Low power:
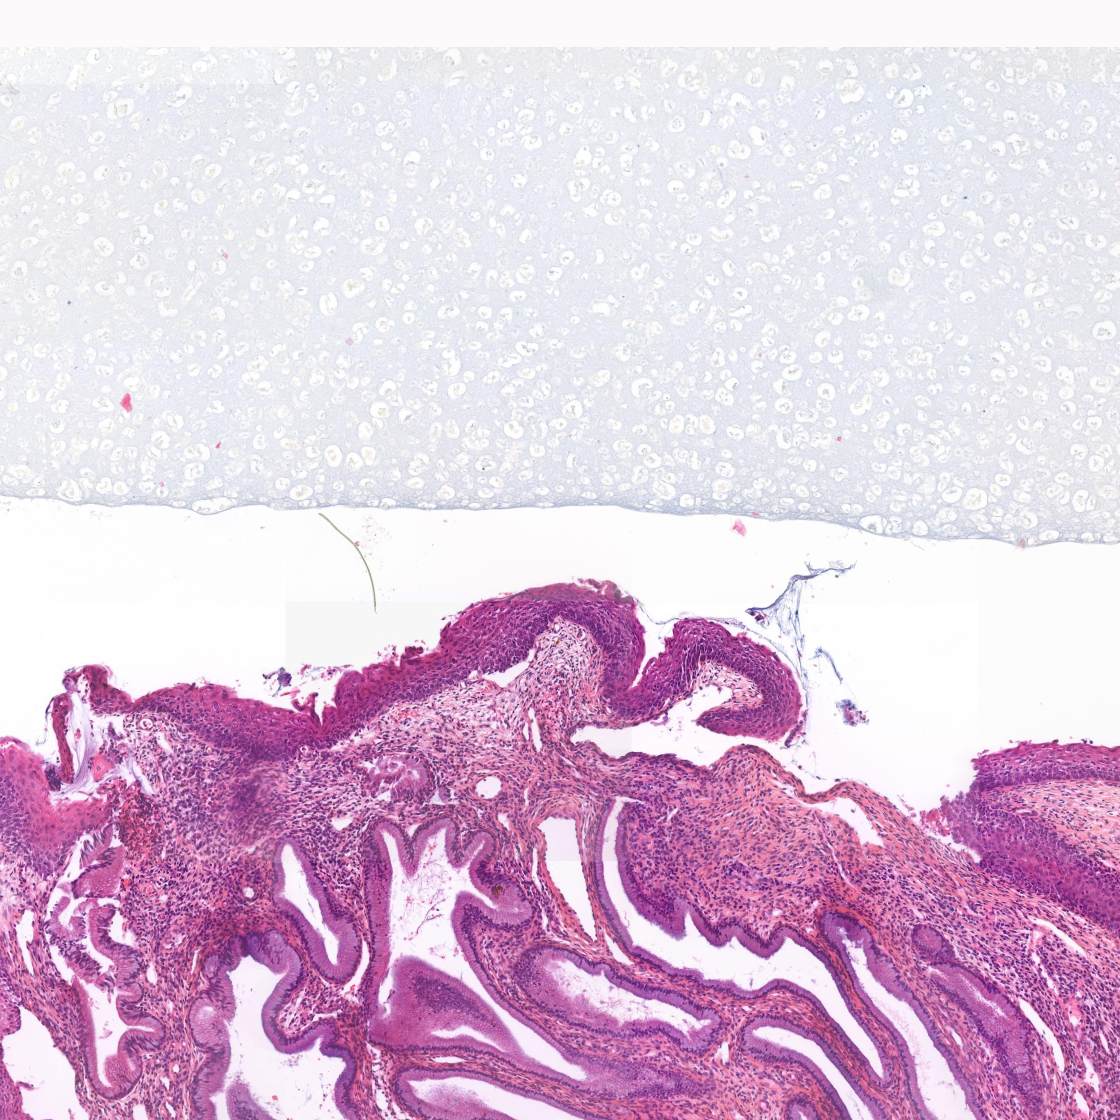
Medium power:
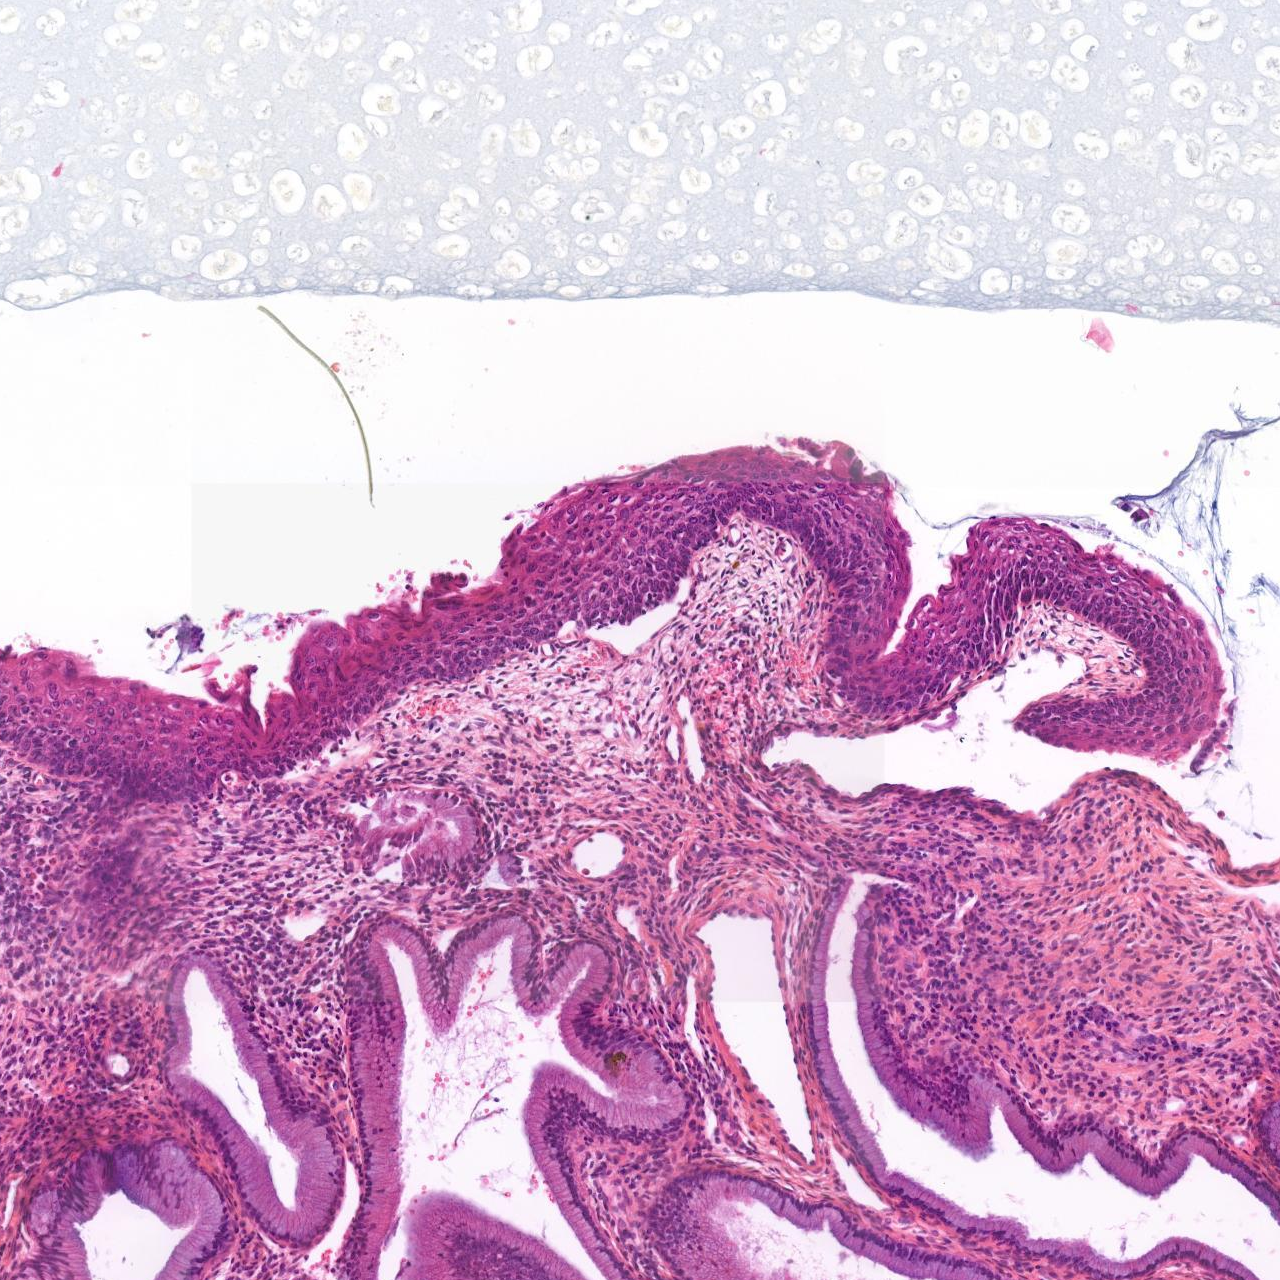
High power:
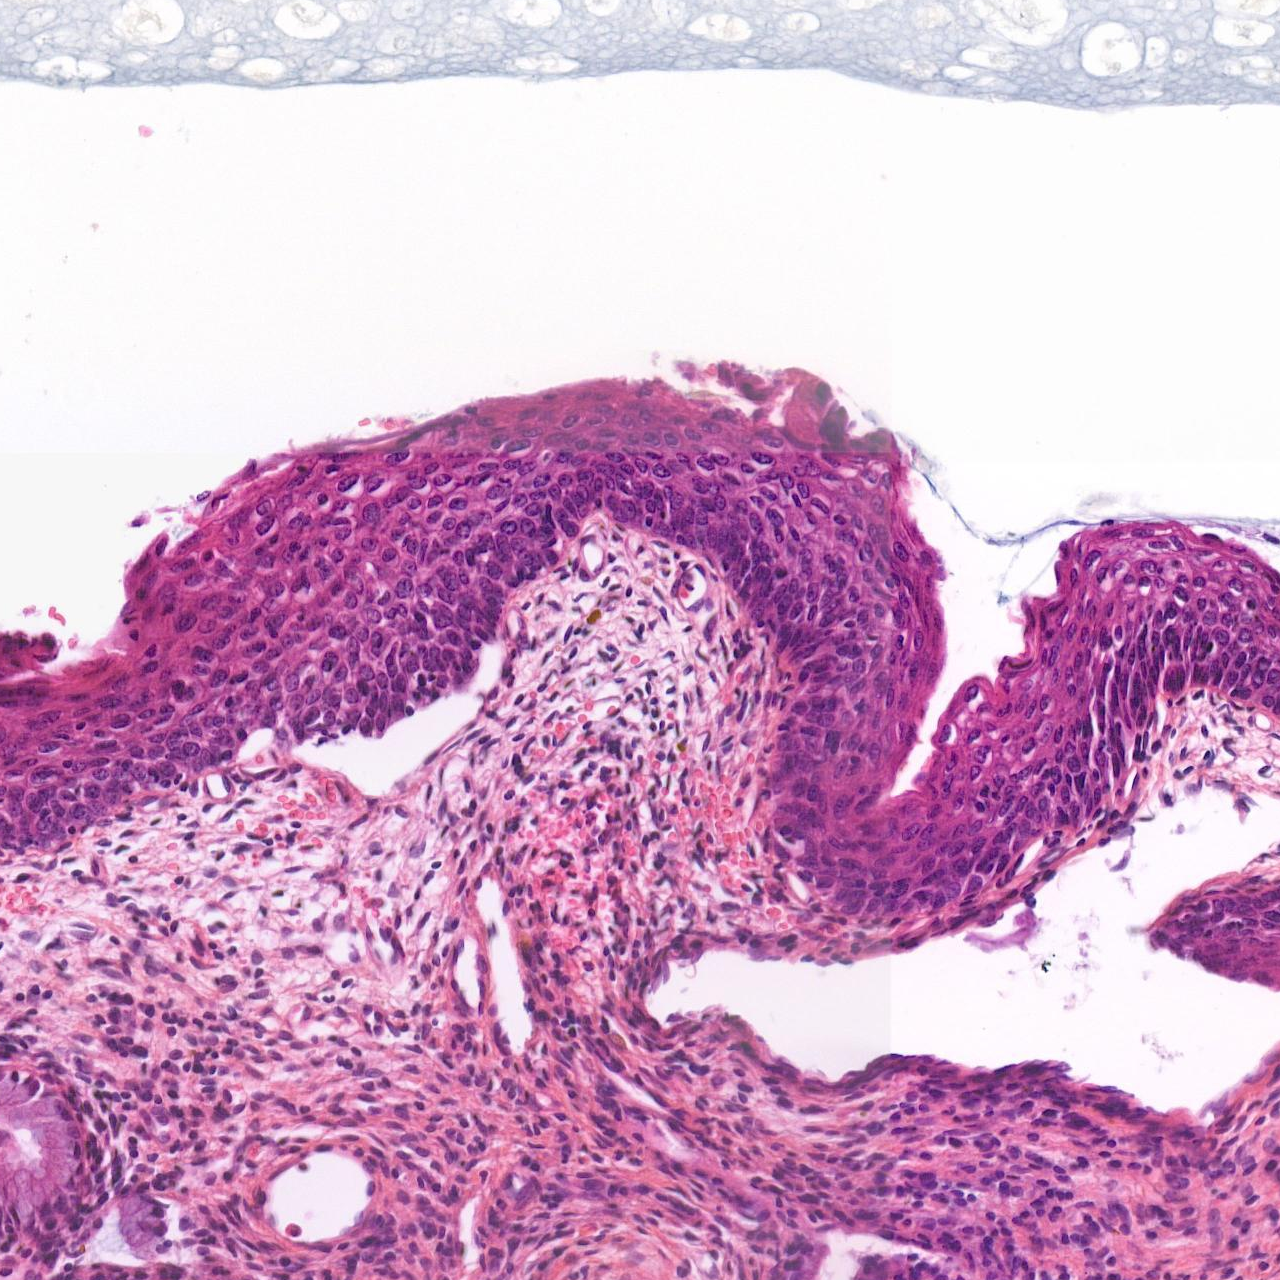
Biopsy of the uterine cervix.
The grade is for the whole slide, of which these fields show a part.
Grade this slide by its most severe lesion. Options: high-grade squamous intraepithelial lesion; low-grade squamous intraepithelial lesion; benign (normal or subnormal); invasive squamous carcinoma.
High-grade squamous intraepithelial lesion.